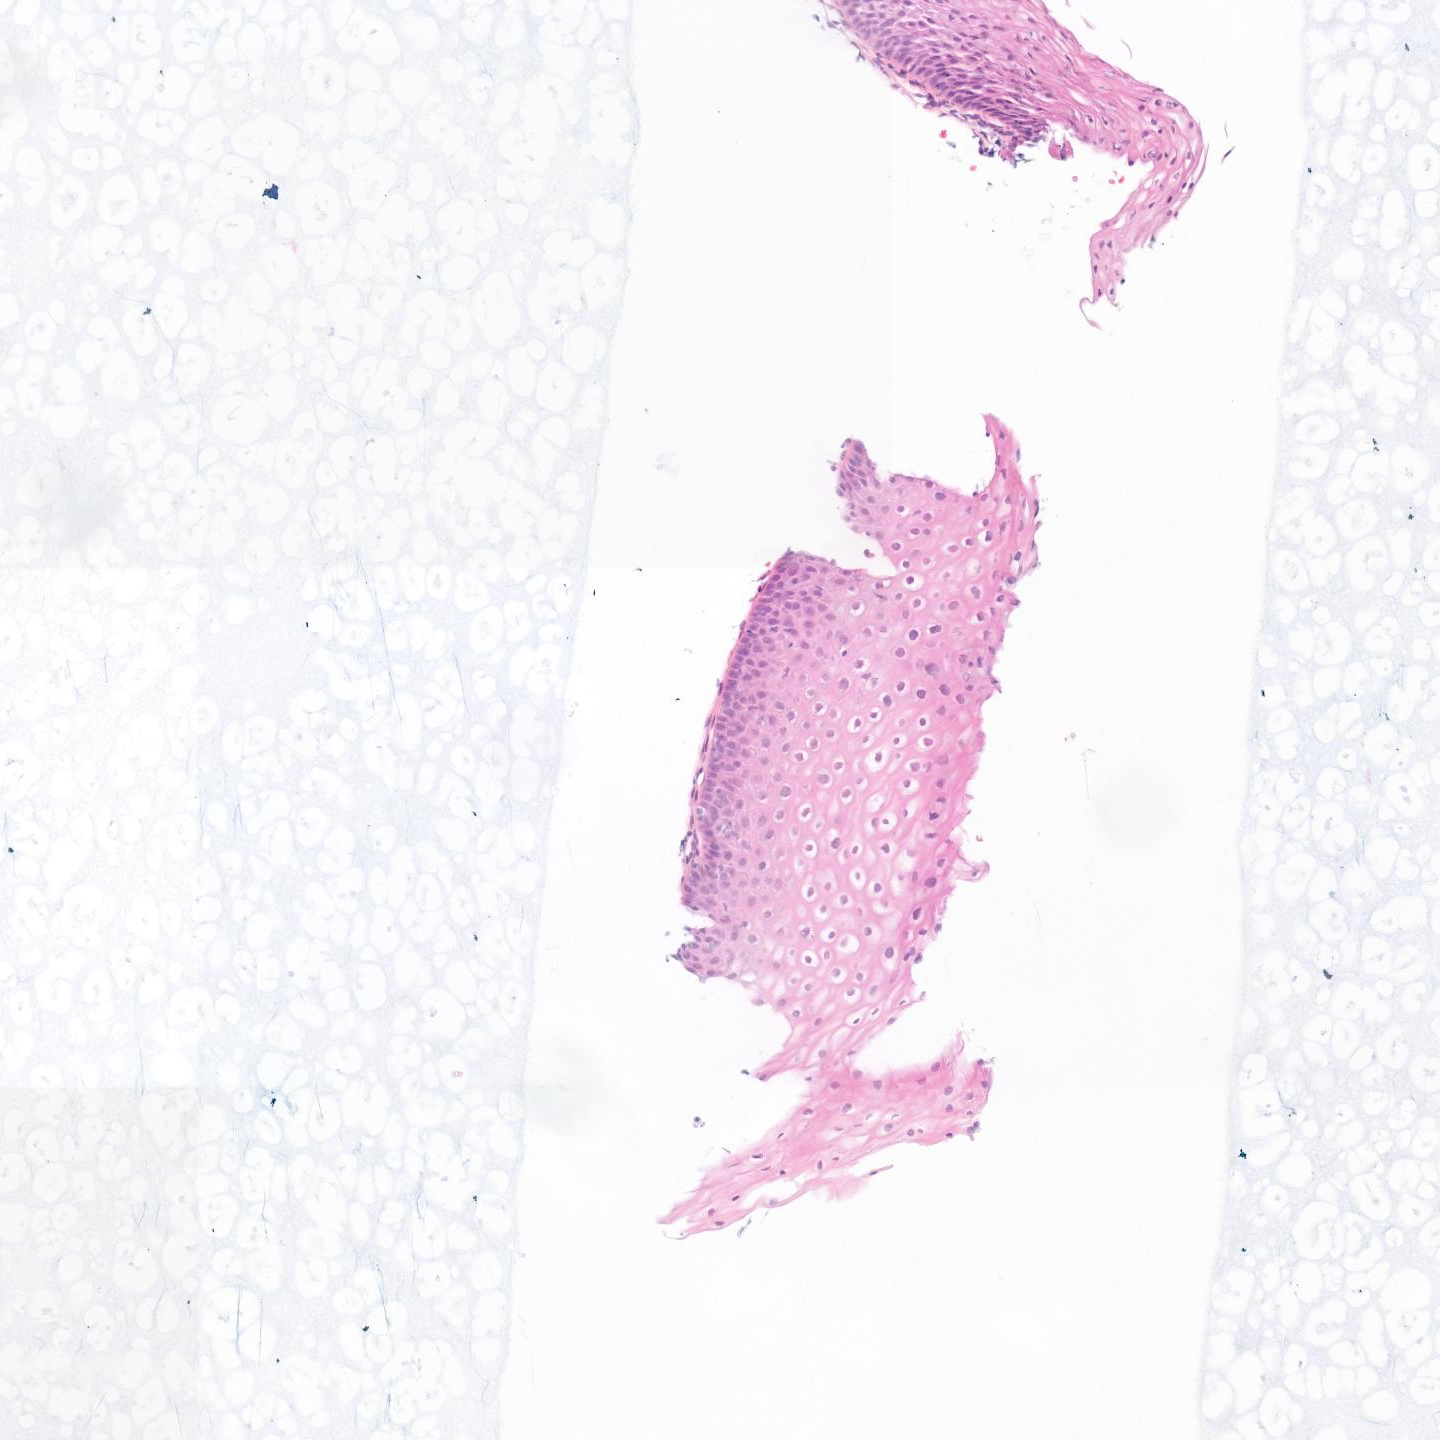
Biopsy of the uterine cervix.
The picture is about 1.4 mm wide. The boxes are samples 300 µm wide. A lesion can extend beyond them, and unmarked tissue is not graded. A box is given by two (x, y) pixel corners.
Low-grade squamous intraepithelial lesion: (767, 486)-(1077, 796); (681, 832)-(991, 1142)